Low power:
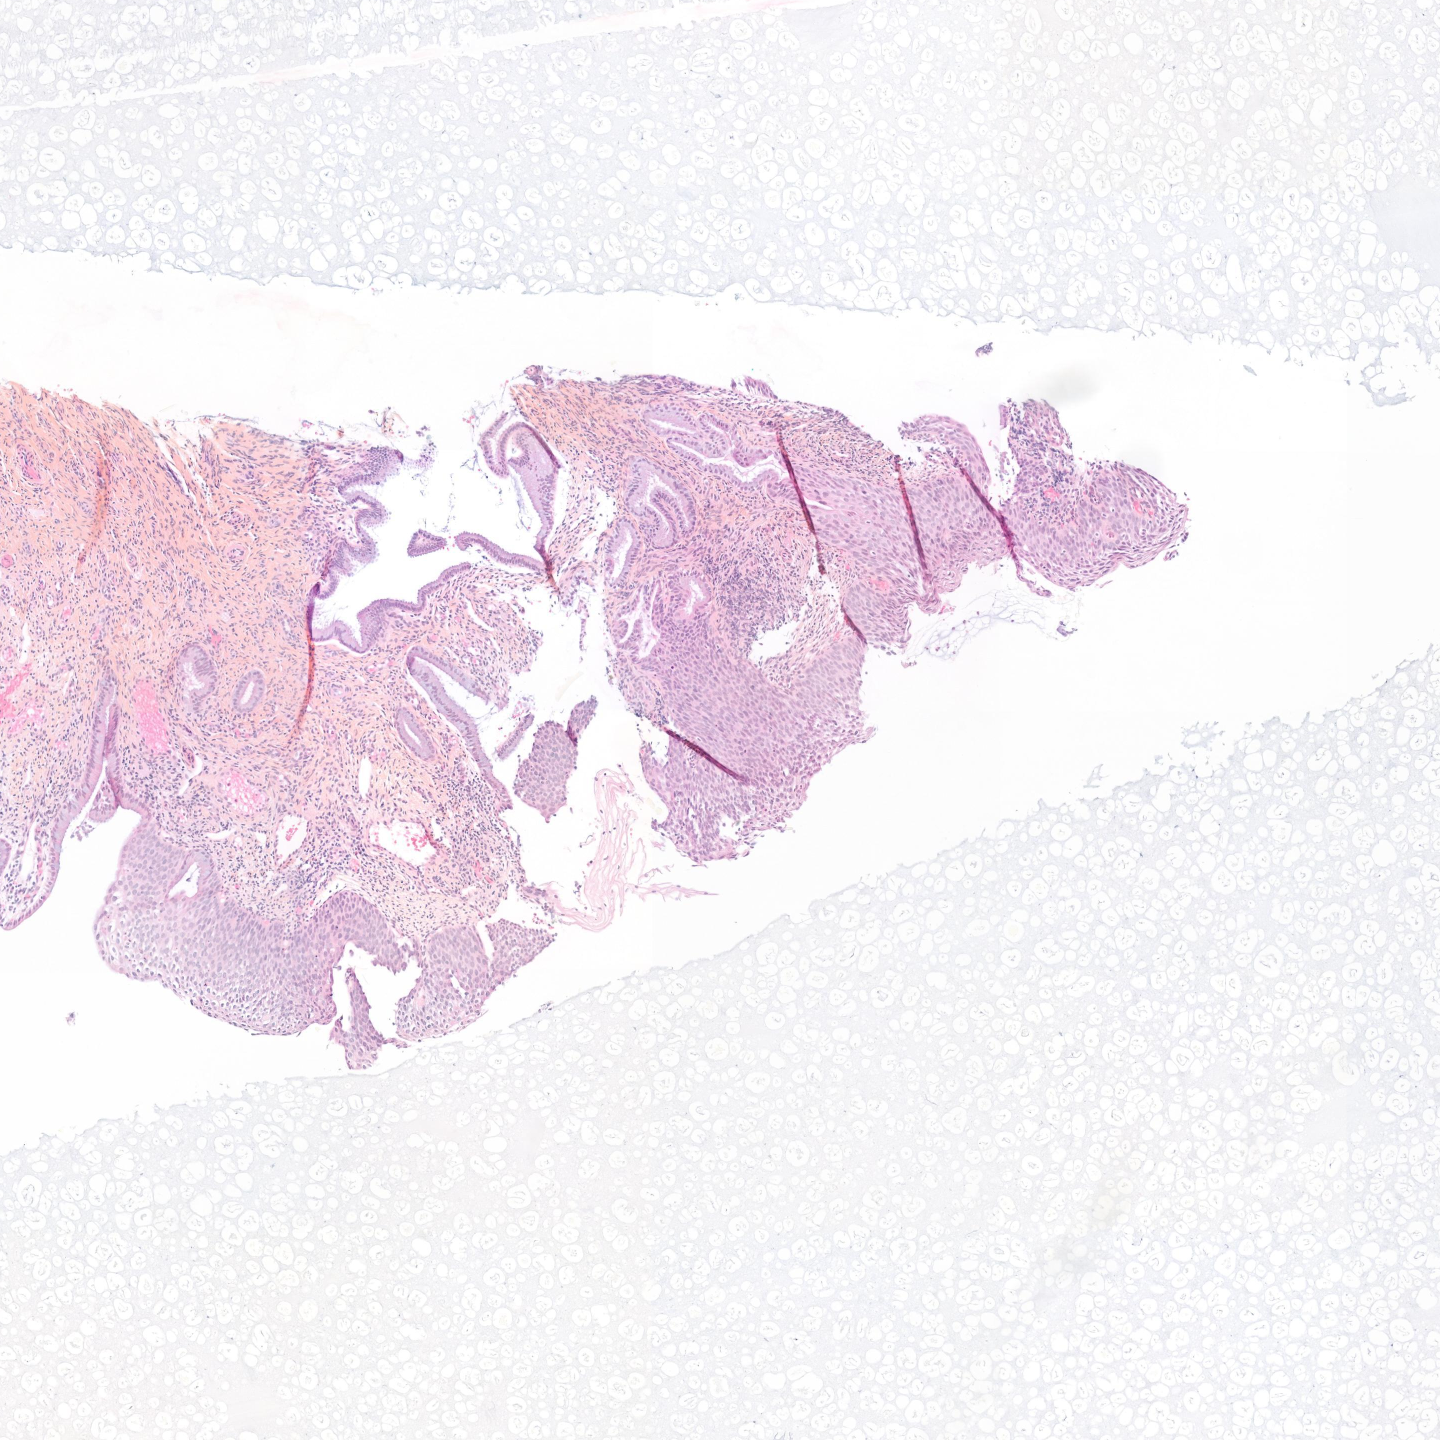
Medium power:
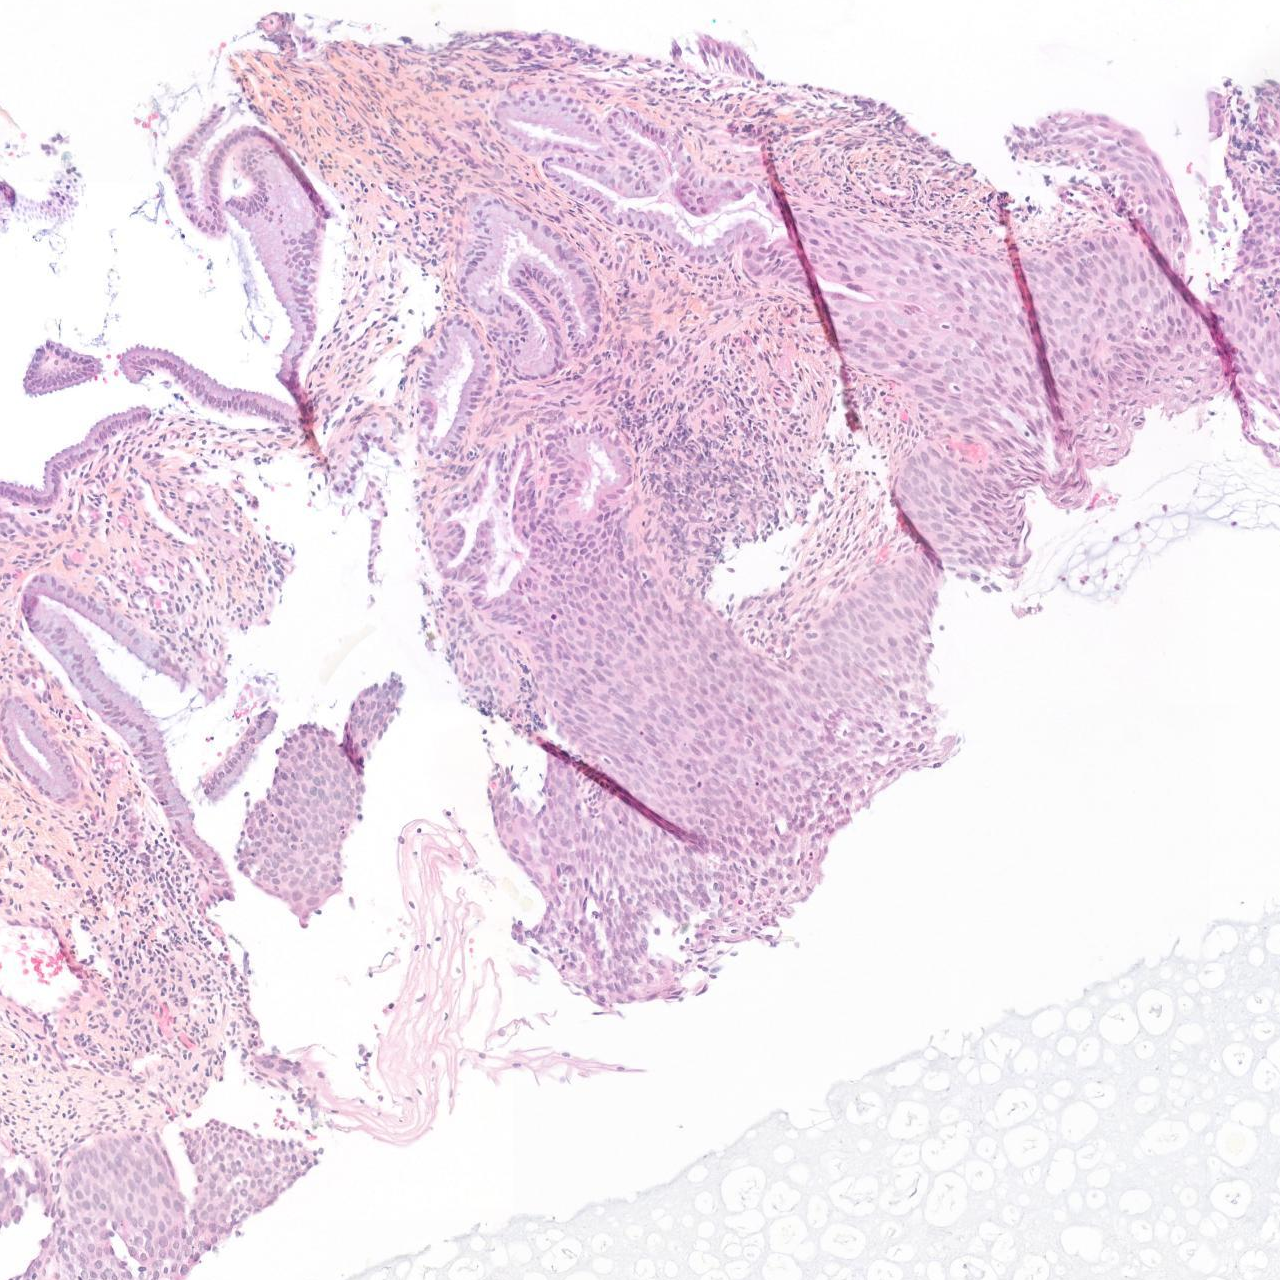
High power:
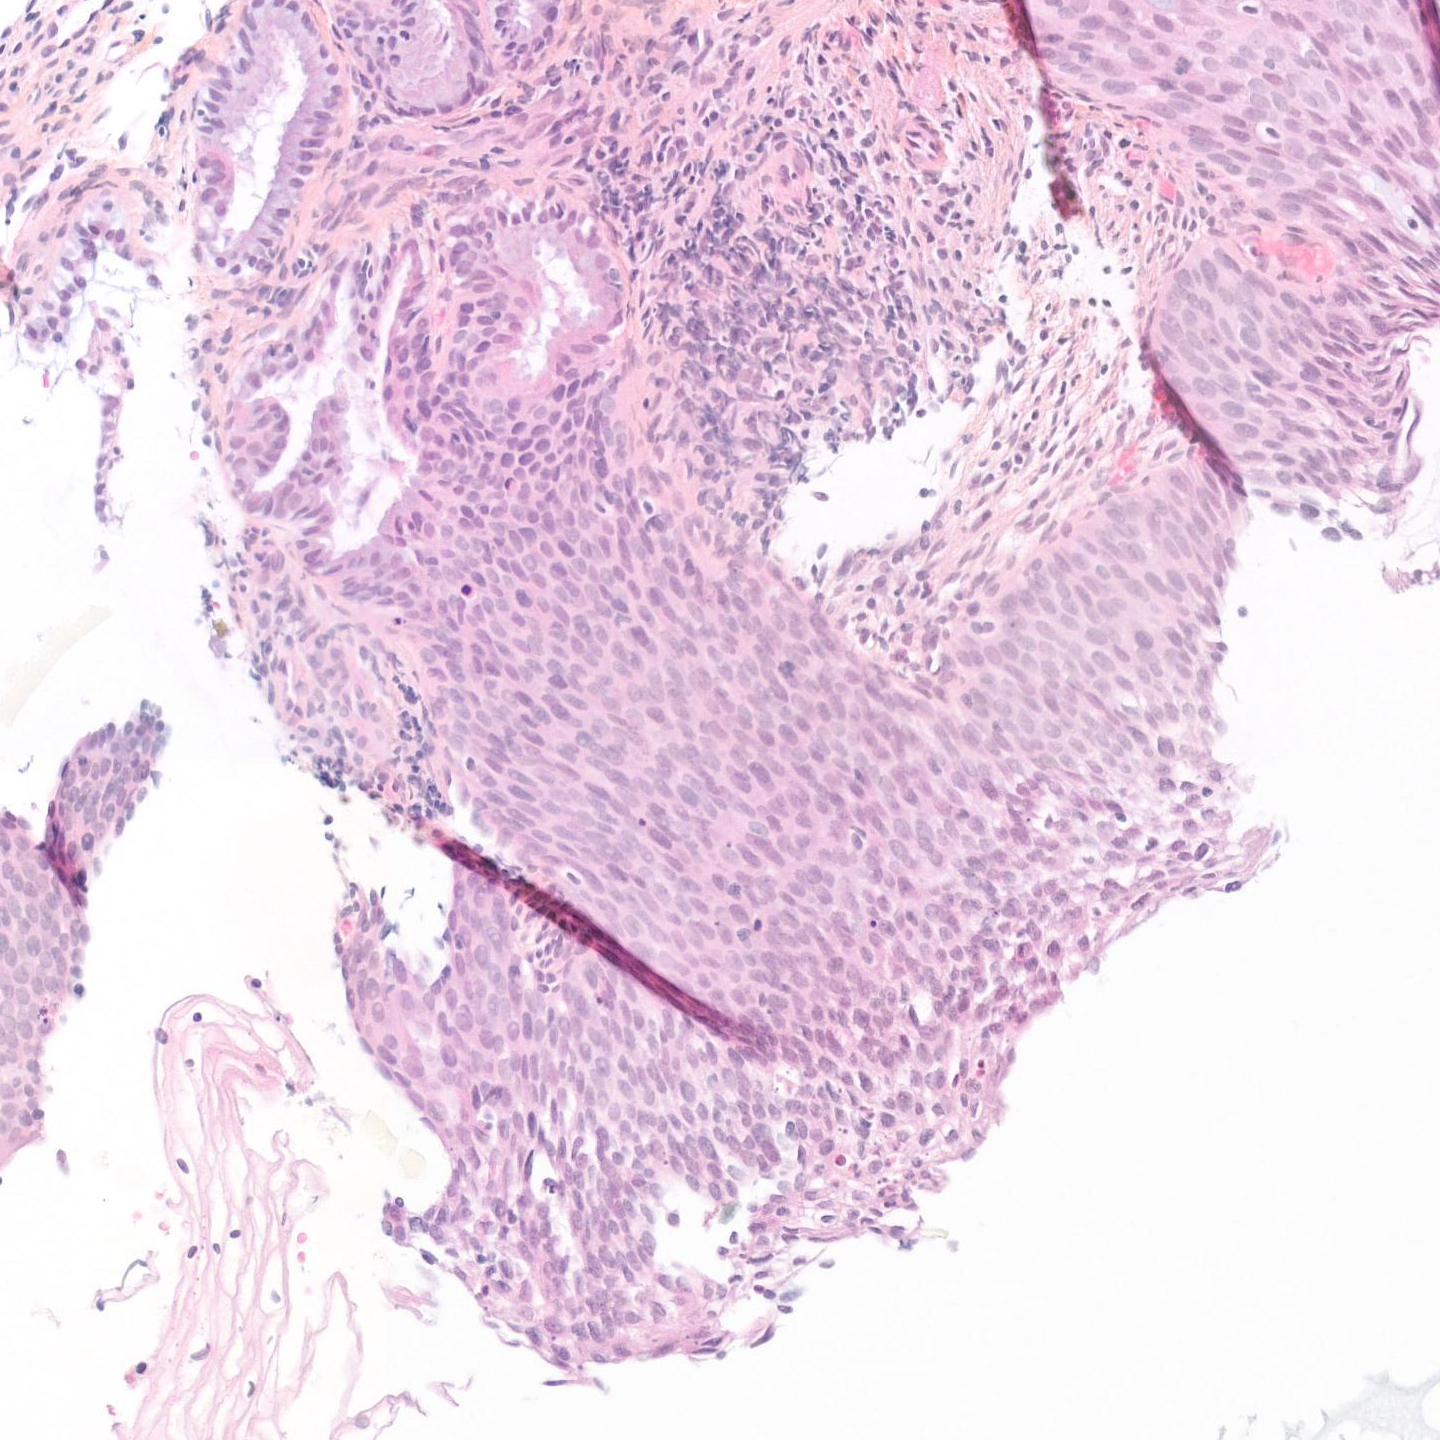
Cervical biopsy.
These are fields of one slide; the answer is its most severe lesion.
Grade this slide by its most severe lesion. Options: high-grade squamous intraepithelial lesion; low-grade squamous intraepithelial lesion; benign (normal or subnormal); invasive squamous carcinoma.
High-grade squamous intraepithelial lesion.